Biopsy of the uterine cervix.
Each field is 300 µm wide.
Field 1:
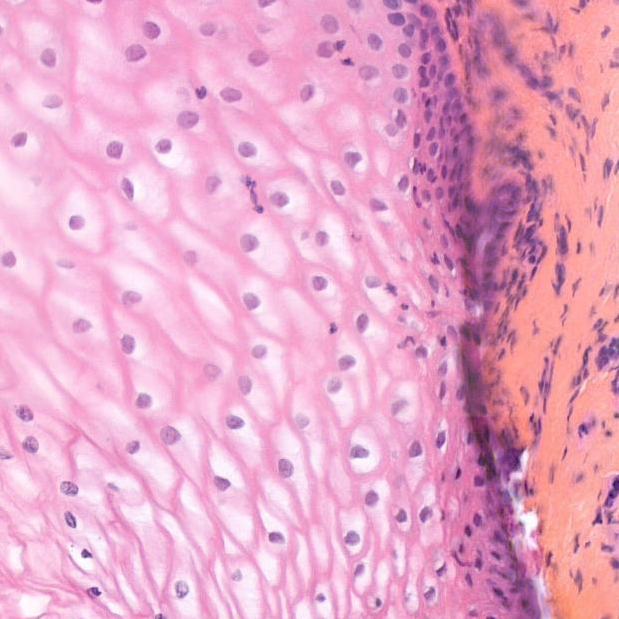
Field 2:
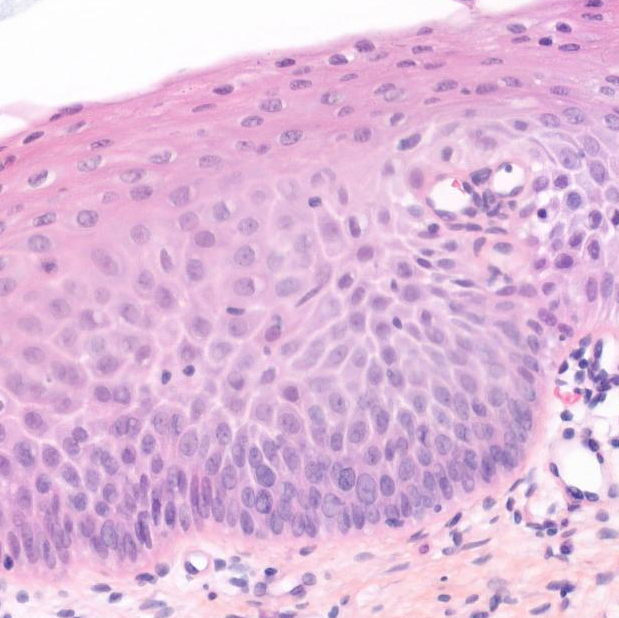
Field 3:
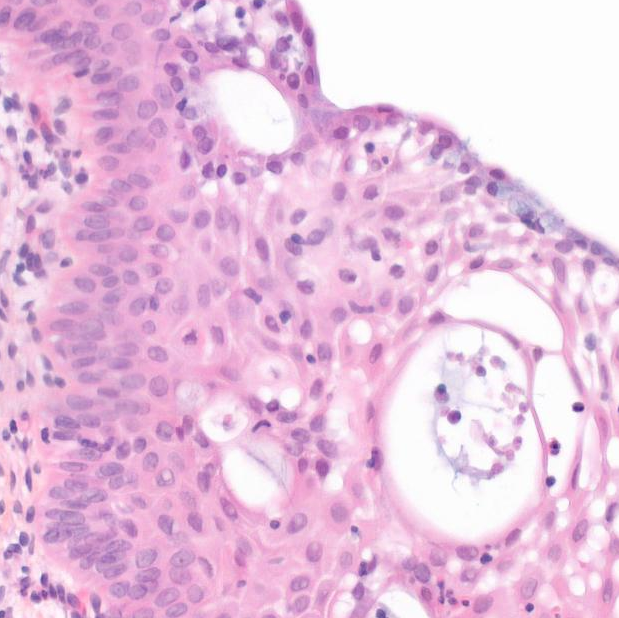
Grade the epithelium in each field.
Field 1: benign.
Field 2: benign.
Field 3: benign.